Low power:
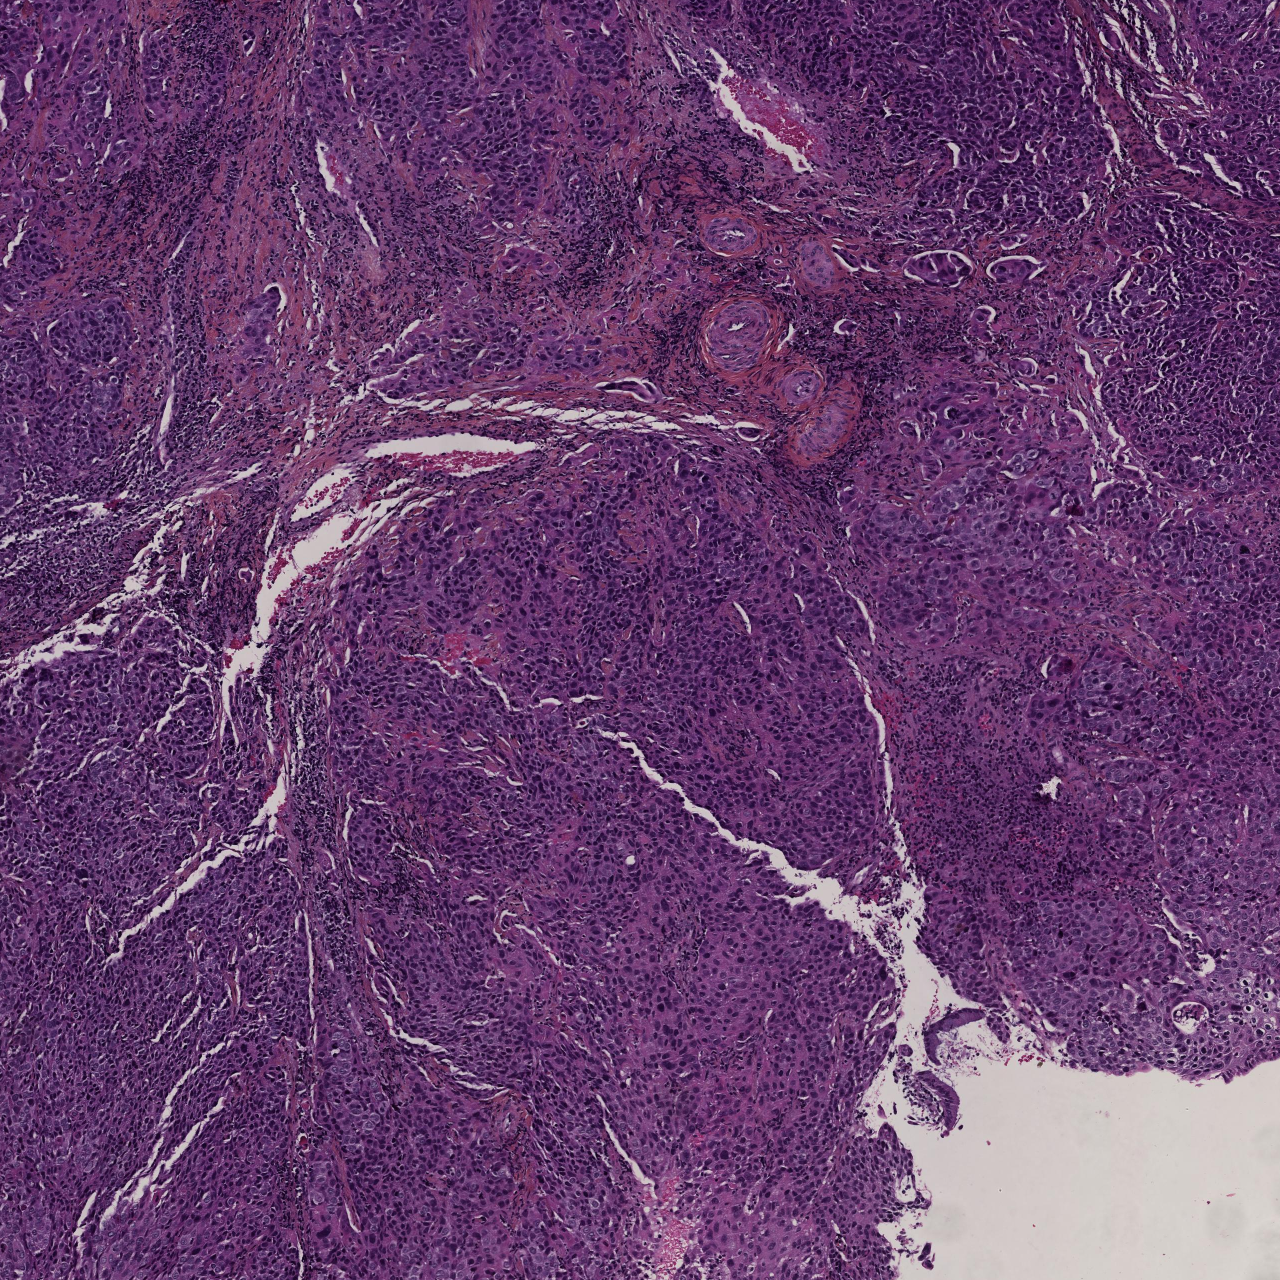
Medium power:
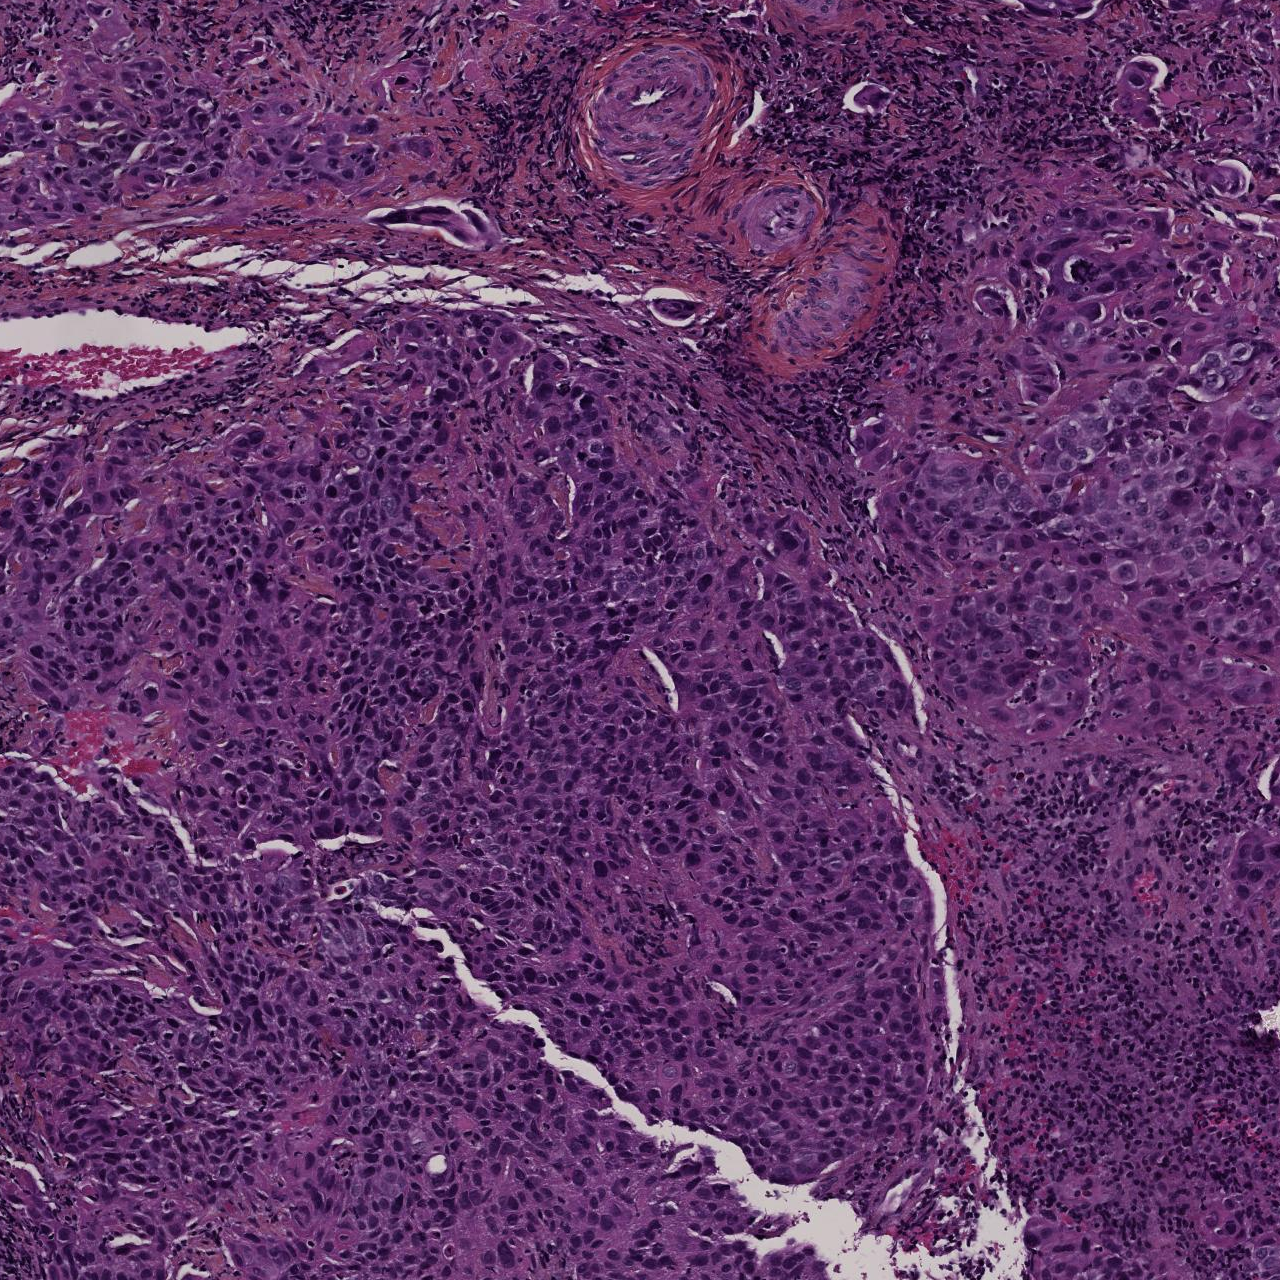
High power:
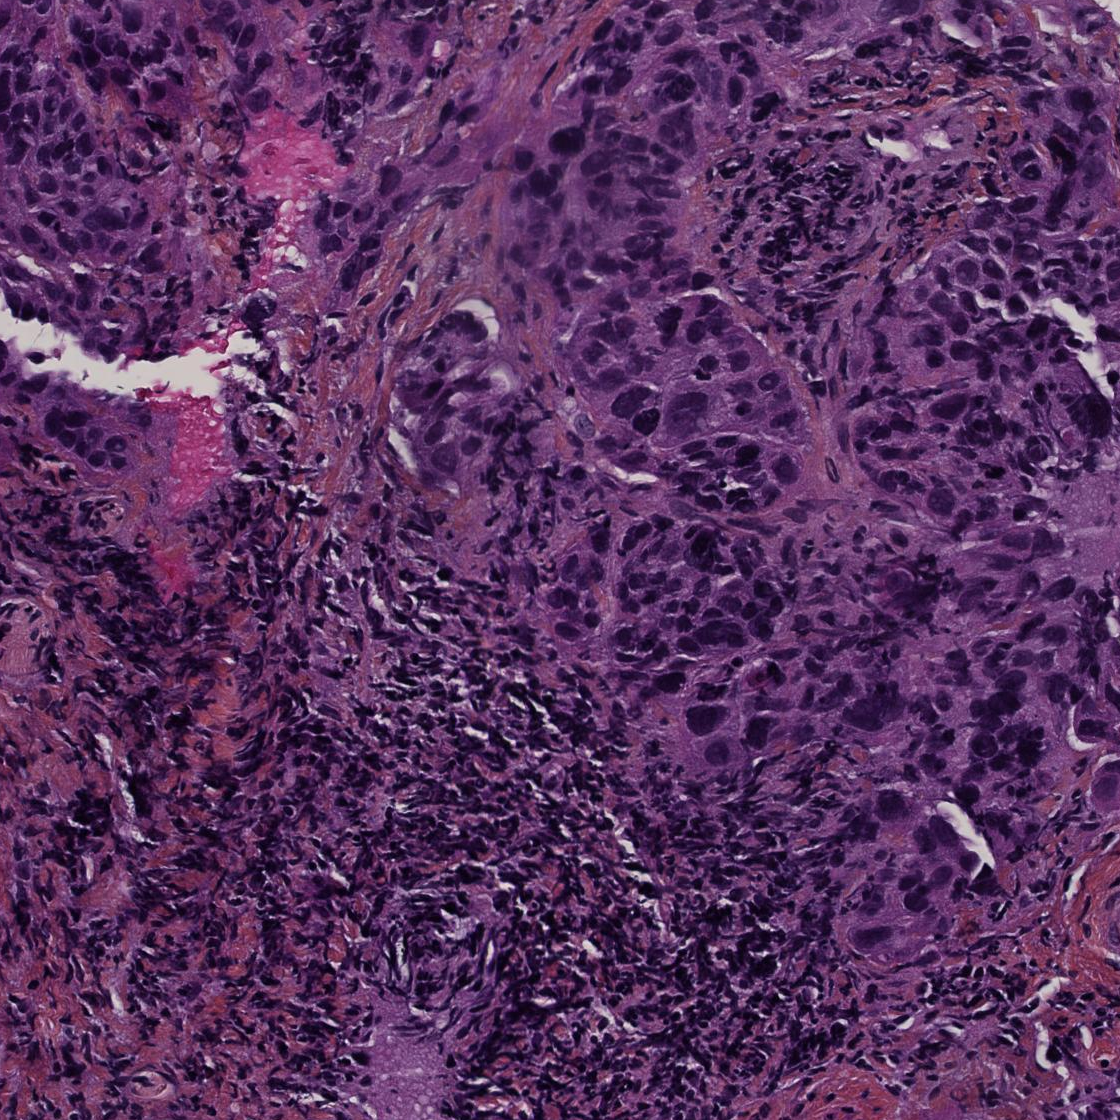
Biopsy of the uterine cervix.
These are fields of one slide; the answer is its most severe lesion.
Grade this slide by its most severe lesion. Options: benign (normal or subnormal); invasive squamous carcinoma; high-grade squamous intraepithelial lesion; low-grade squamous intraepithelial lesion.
Invasive squamous carcinoma.